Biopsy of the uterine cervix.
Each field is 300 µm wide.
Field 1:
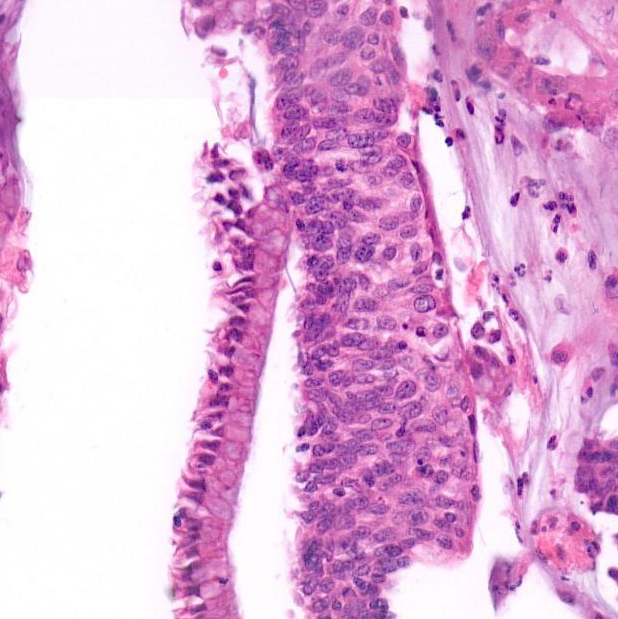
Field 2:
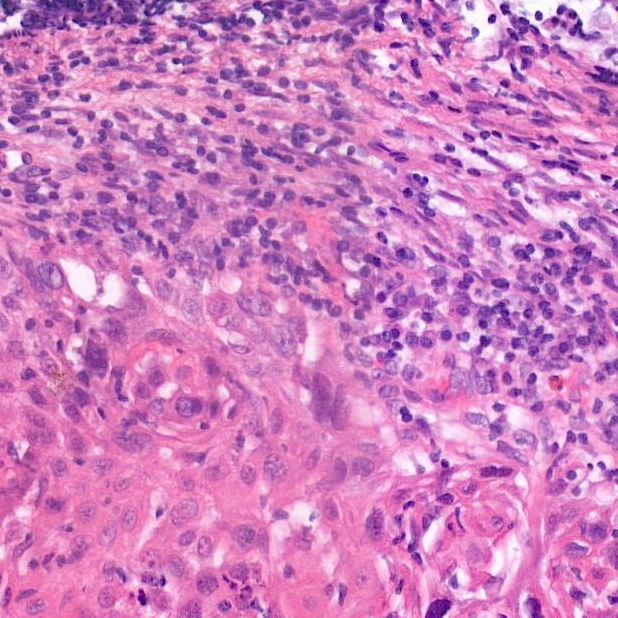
Field 1: high-grade squamous intraepithelial lesion.
Field 2: invasive squamous carcinoma.